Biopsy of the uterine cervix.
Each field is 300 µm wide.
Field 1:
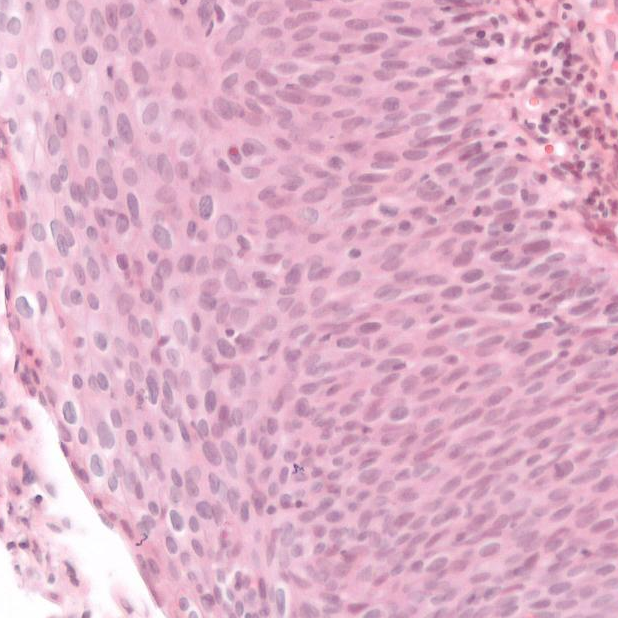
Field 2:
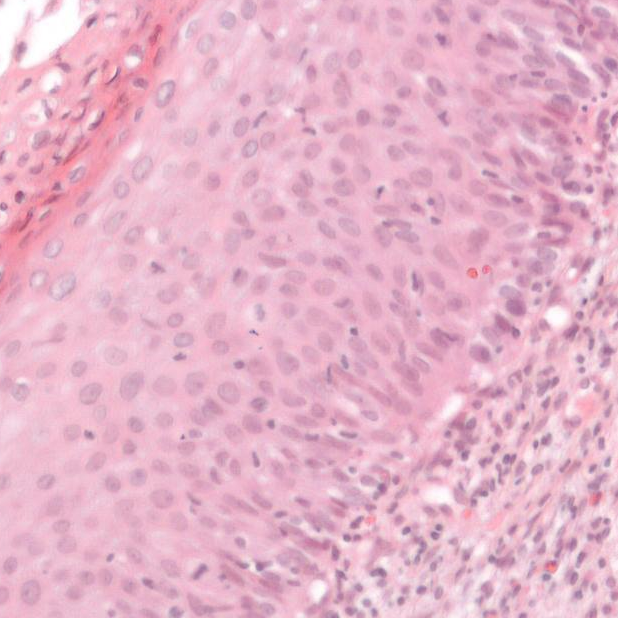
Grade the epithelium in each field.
Field 1: HSIL (high-grade squamous intraepithelial lesion).
Field 2: HSIL (high-grade squamous intraepithelial lesion).